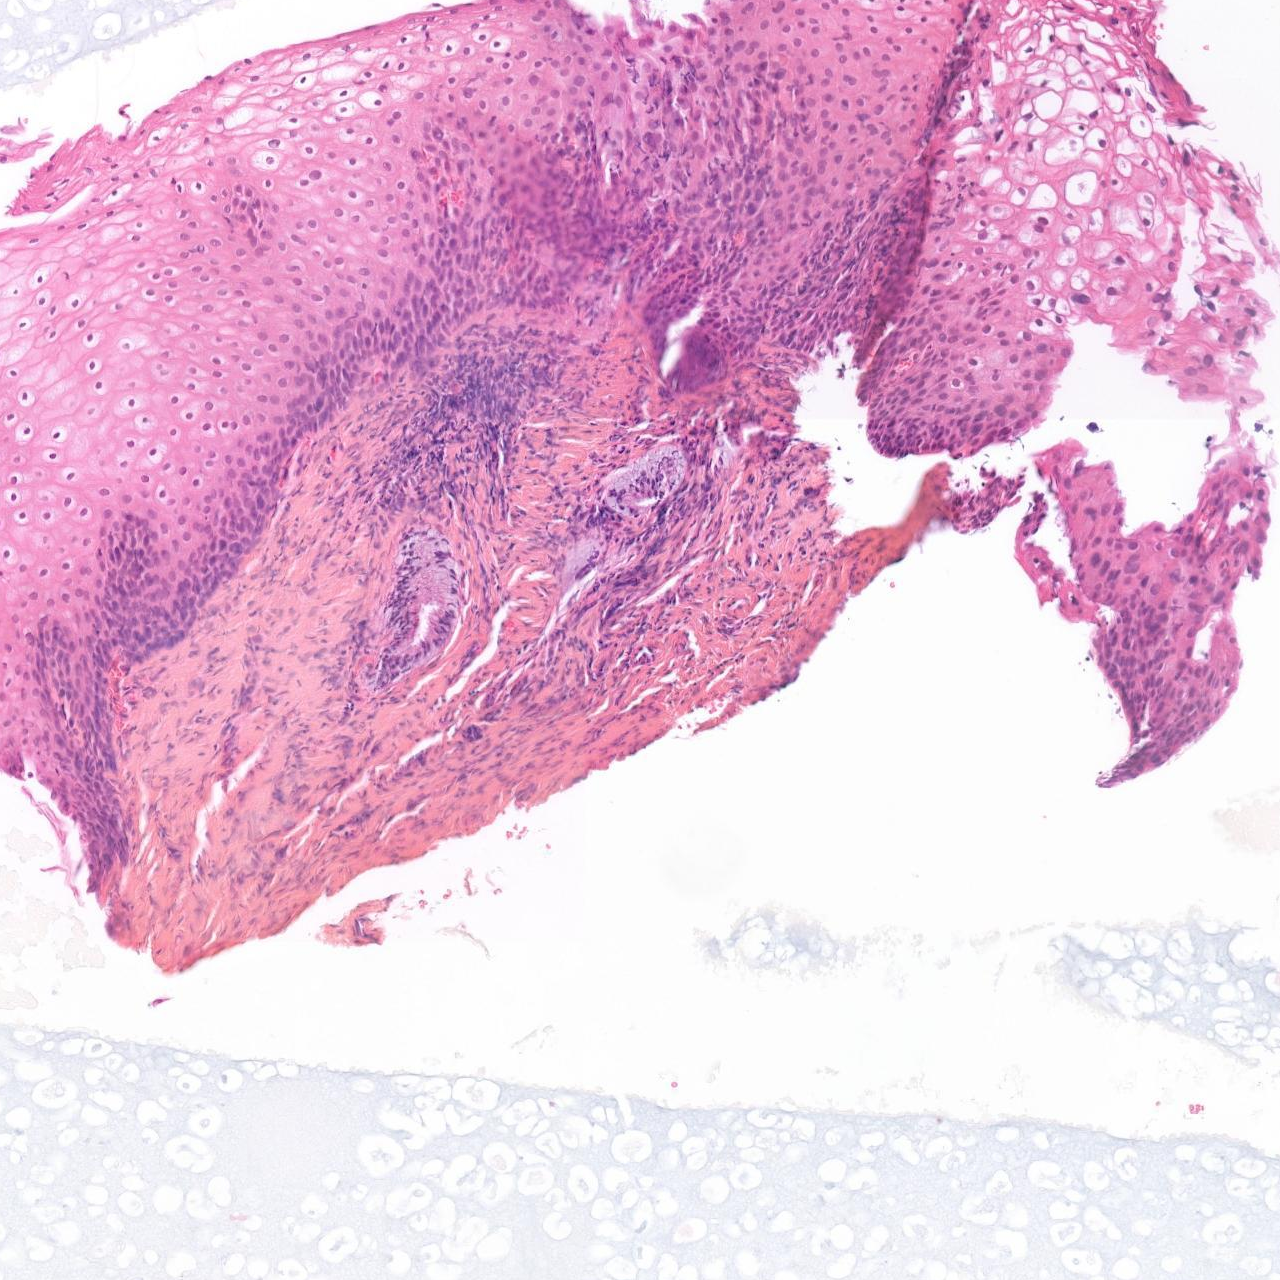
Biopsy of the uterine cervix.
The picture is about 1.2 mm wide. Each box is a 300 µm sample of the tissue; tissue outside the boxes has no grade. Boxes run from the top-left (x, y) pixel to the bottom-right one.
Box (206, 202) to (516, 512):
Benign.
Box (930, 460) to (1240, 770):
Low-grade squamous intraepithelial lesion.
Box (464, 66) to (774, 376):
Benign.
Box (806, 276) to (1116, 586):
Low-grade squamous intraepithelial lesion.
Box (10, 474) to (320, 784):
Benign.